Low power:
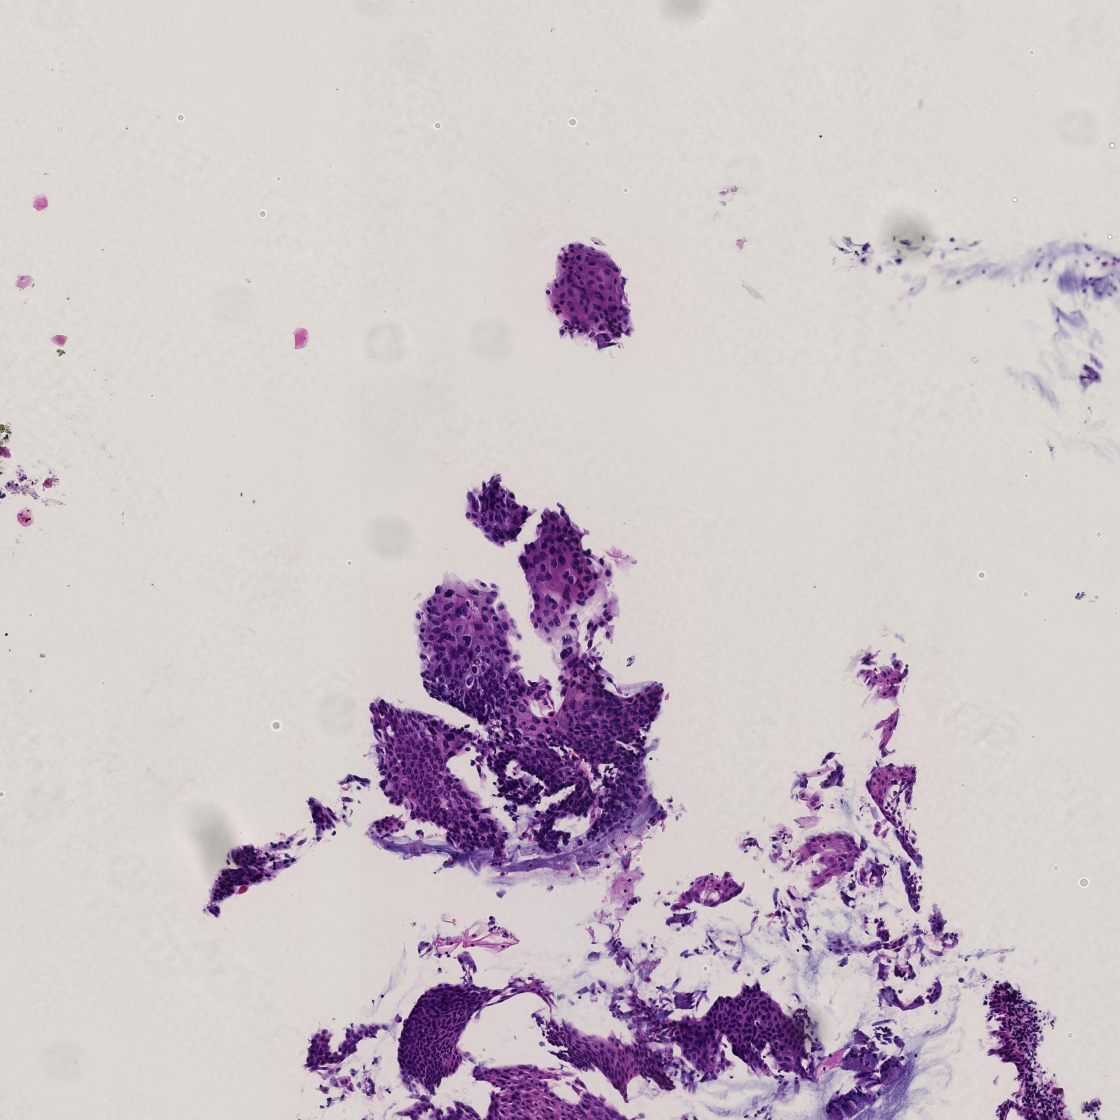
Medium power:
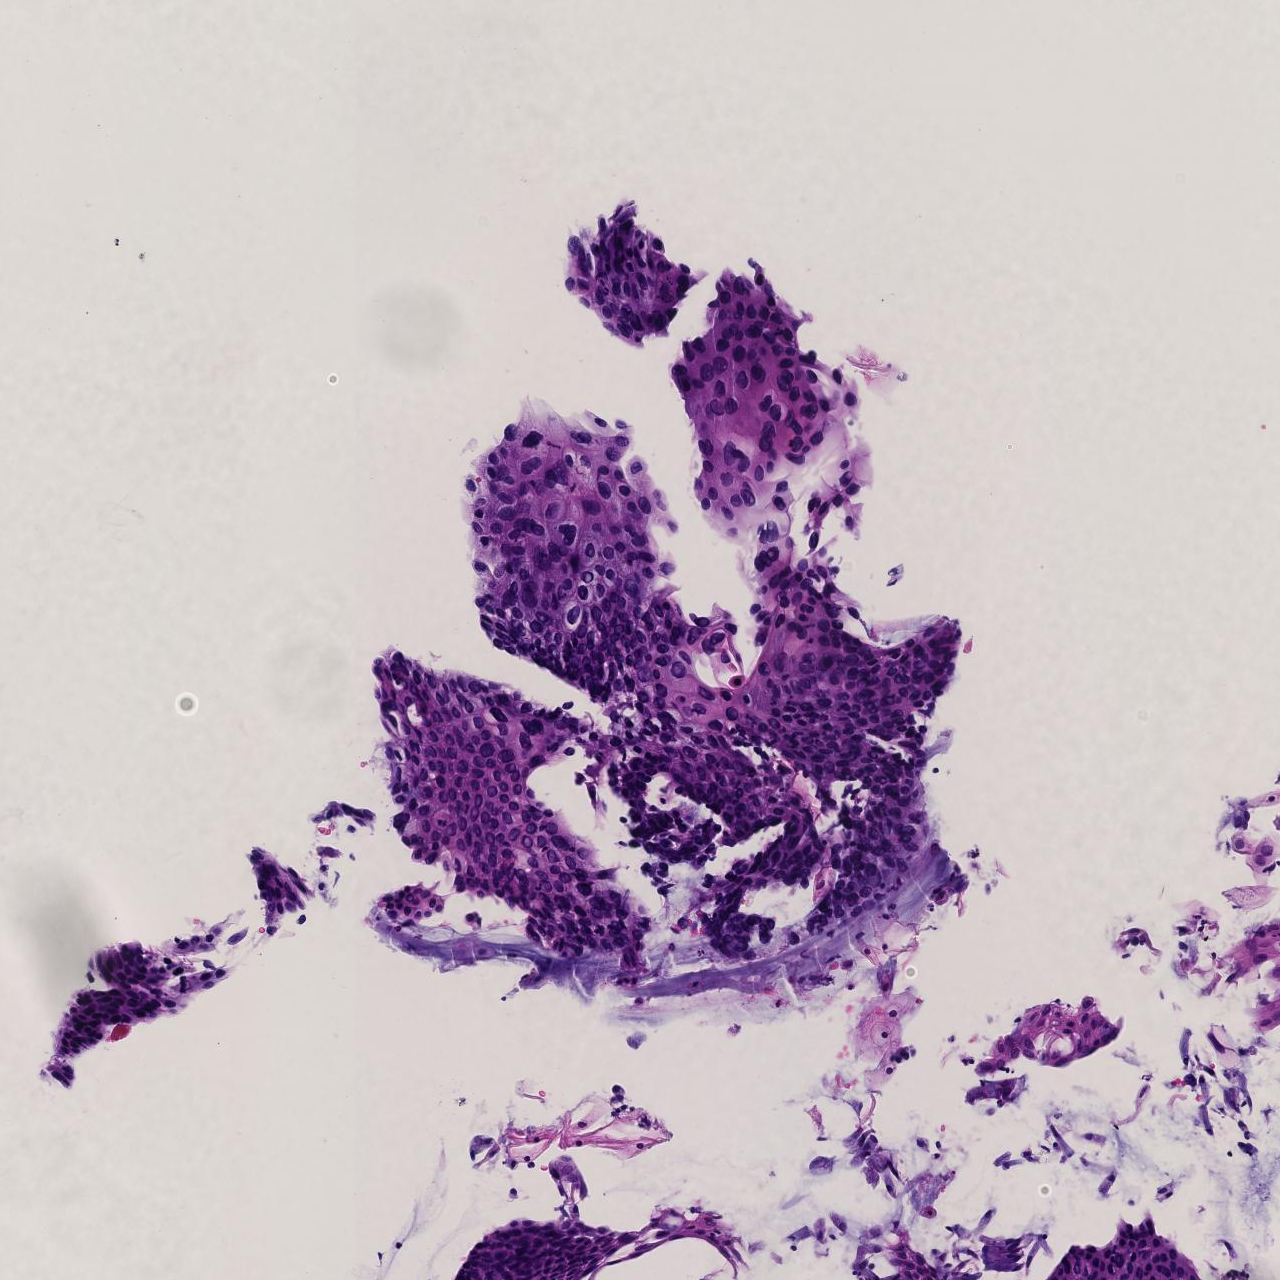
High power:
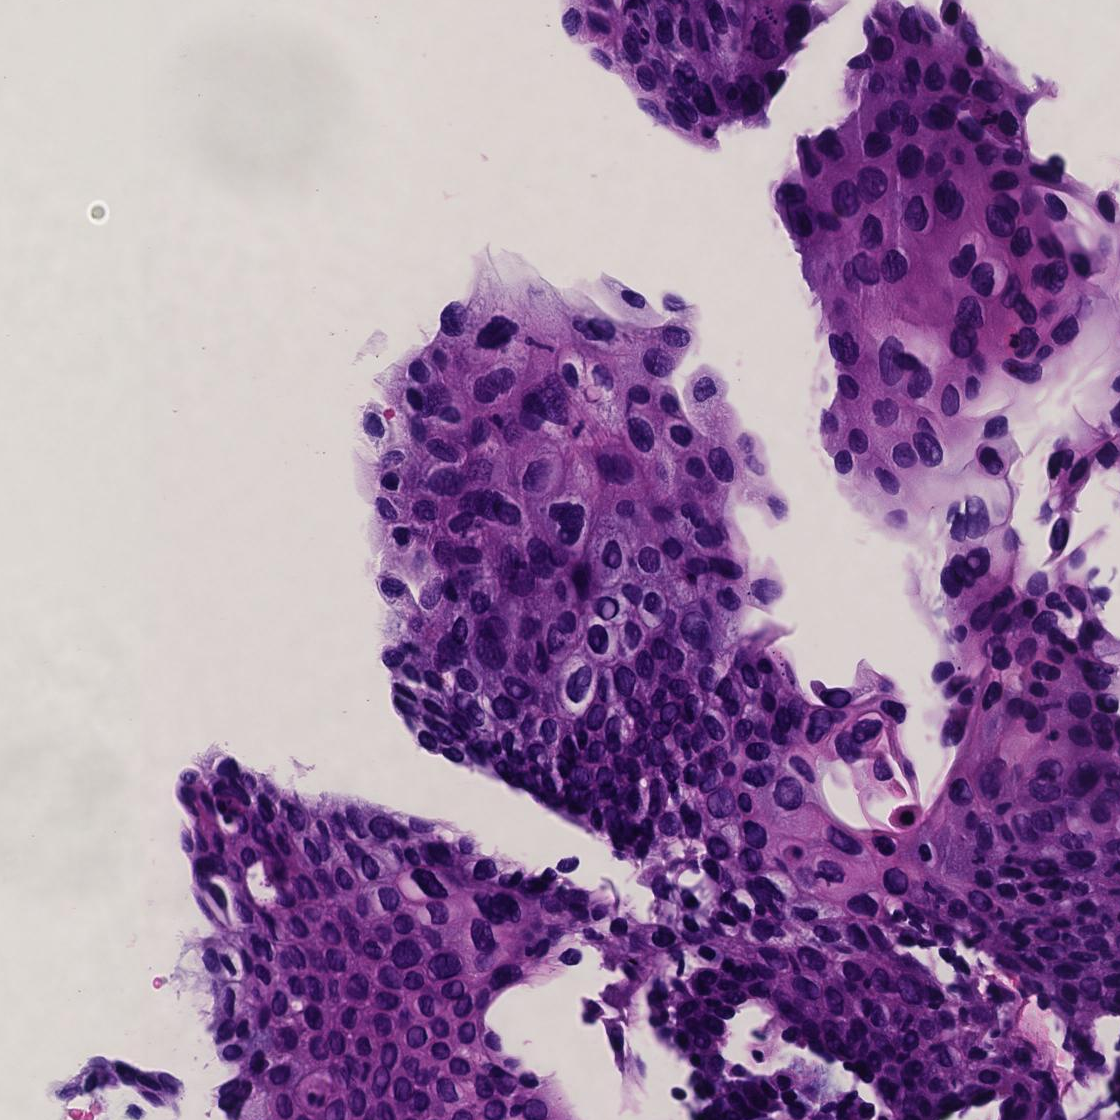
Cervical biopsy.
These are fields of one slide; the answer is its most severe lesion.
Low-grade squamous intraepithelial lesion.